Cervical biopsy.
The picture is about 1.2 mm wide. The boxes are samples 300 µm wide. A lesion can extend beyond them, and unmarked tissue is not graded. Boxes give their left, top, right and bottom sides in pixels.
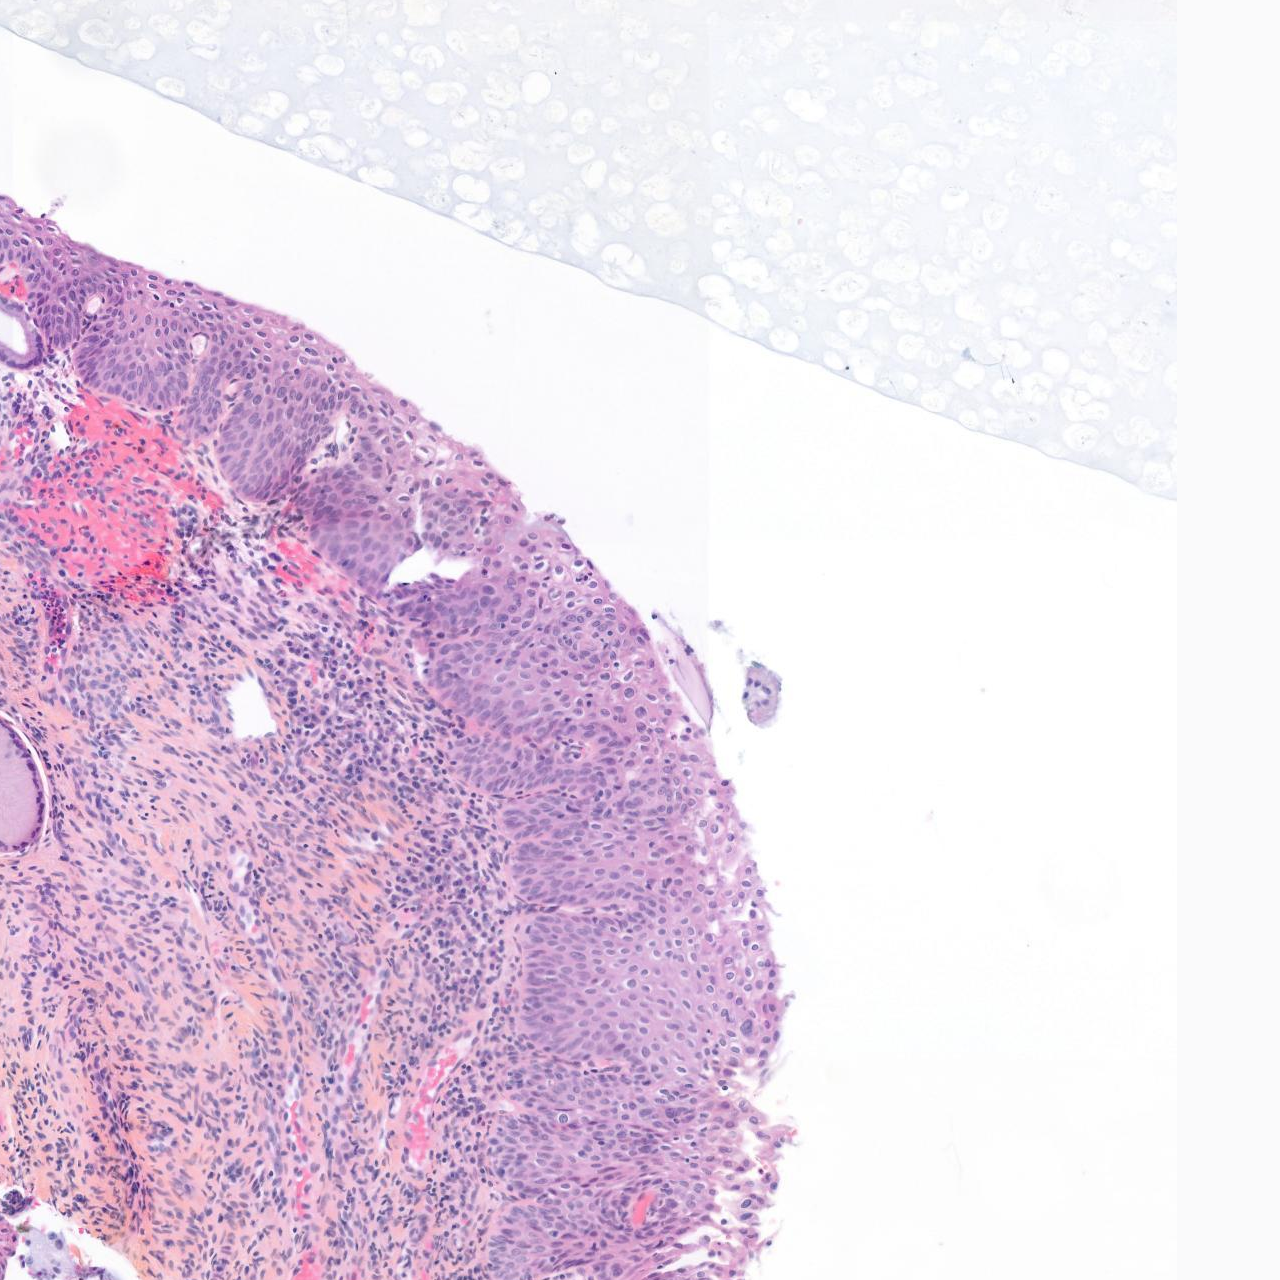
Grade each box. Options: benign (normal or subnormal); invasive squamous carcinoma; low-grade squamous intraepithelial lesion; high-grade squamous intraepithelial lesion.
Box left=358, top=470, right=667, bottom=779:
Low-grade squamous intraepithelial lesion.
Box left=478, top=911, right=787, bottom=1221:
Low-grade squamous intraepithelial lesion.
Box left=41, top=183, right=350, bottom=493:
Low-grade squamous intraepithelial lesion.